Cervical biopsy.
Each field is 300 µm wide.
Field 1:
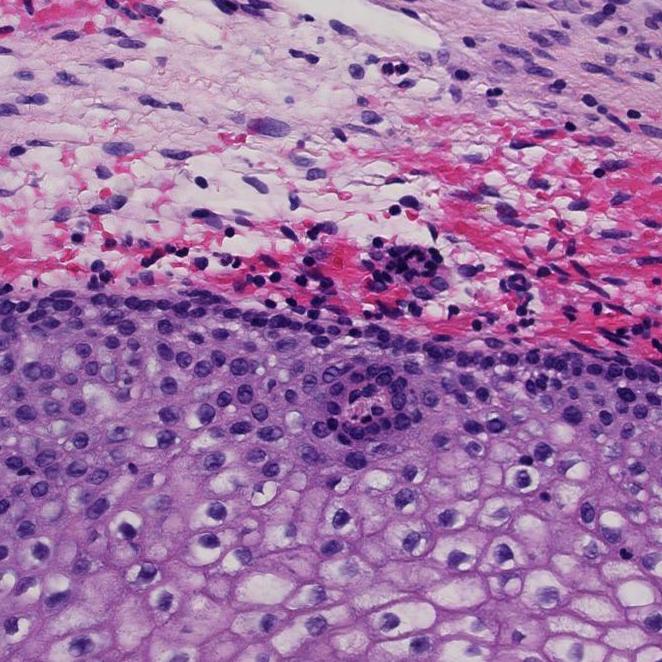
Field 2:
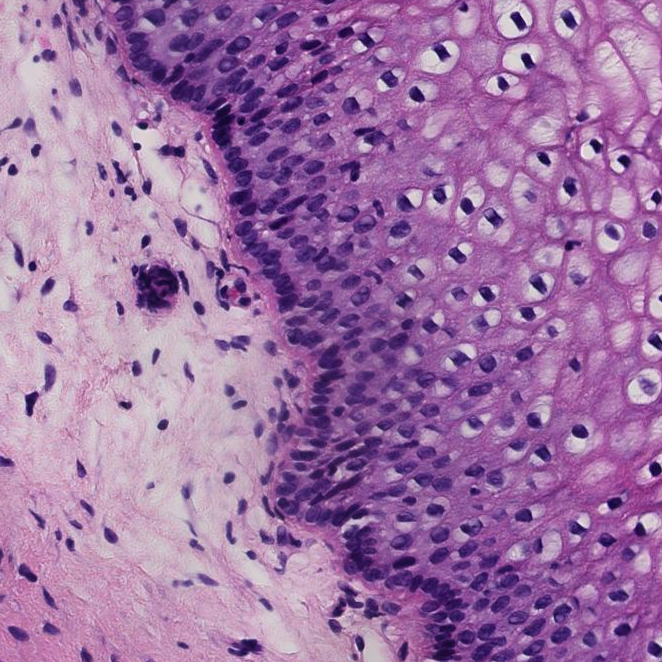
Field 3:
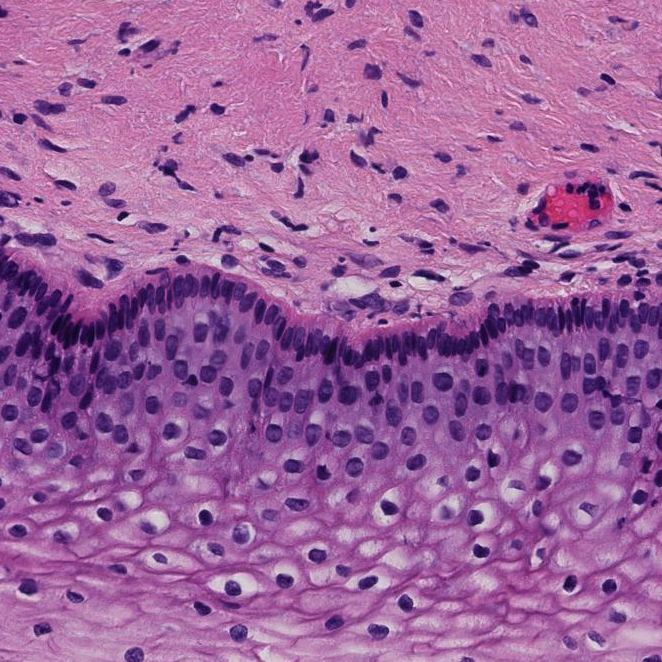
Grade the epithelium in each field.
Field 1: benign (normal or subnormal).
Field 2: benign (normal or subnormal).
Field 3: benign (normal or subnormal).